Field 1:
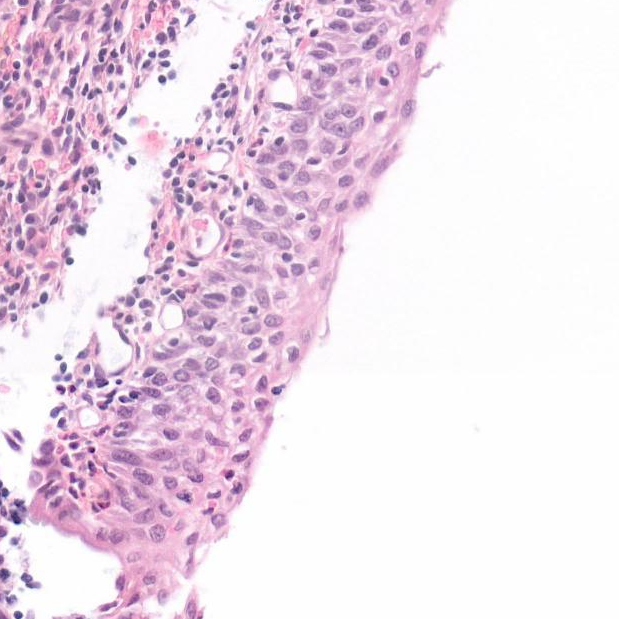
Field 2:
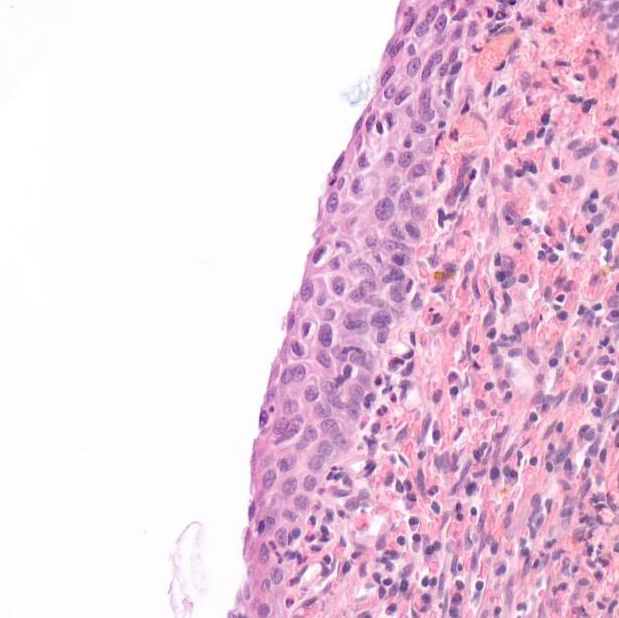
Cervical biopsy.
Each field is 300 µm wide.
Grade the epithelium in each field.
Field 1: low-grade squamous intraepithelial lesion.
Field 2: low-grade squamous intraepithelial lesion.